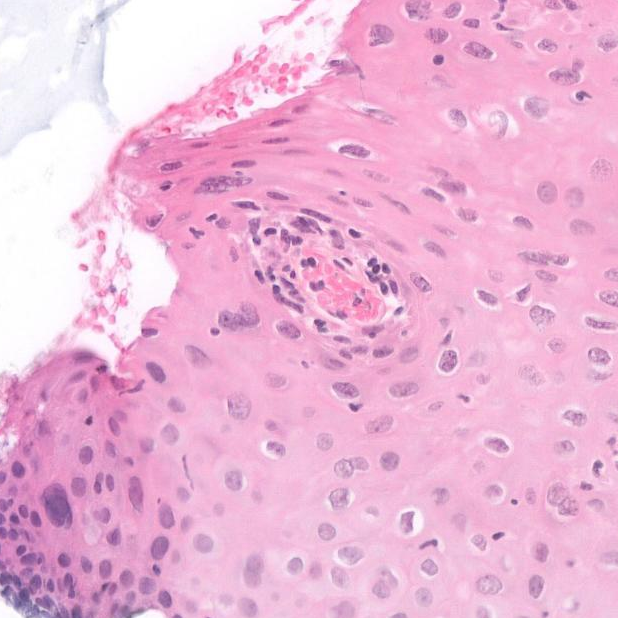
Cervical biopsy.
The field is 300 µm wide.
Low-grade squamous intraepithelial lesion.